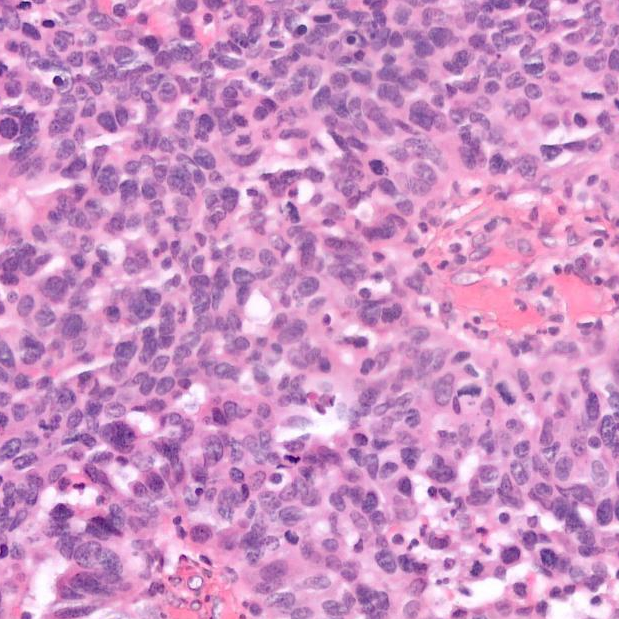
Cervical biopsy.
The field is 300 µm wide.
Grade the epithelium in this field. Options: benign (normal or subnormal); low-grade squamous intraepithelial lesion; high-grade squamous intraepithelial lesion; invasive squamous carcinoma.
Invasive squamous carcinoma.